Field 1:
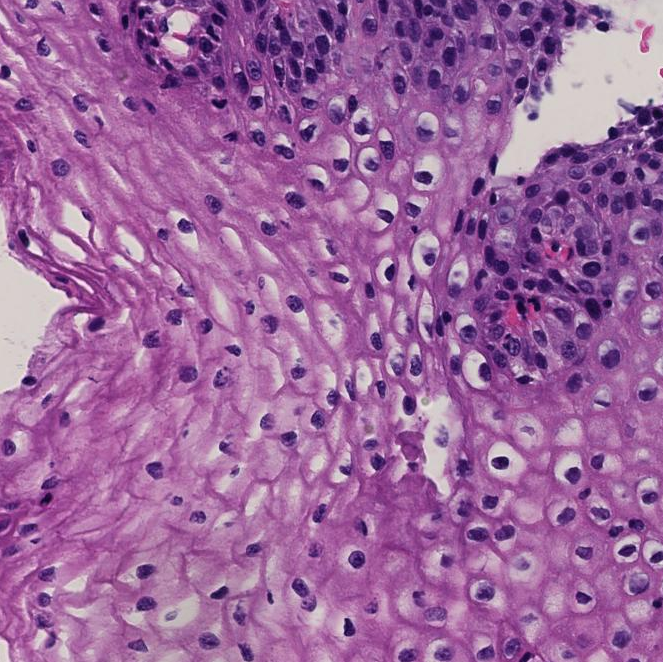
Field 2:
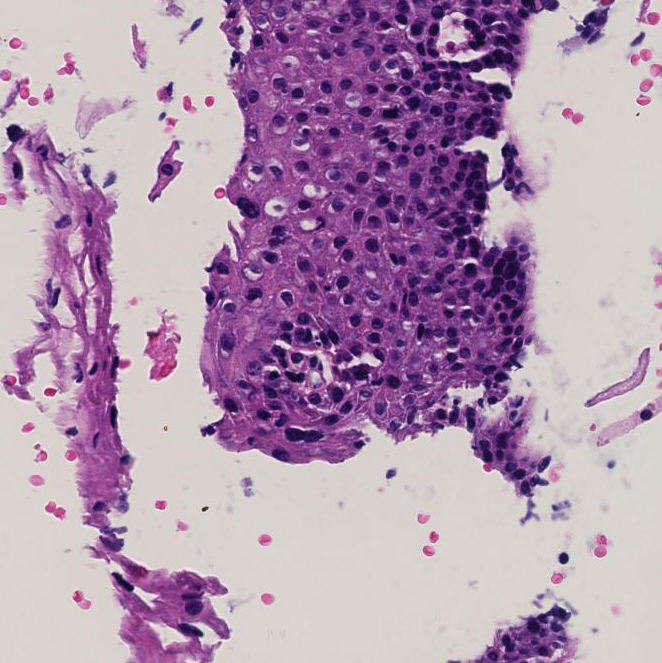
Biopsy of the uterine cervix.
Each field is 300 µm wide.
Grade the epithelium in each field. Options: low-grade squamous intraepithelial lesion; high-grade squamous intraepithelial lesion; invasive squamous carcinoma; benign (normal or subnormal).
Field 1: low-grade squamous intraepithelial lesion.
Field 2: low-grade squamous intraepithelial lesion.